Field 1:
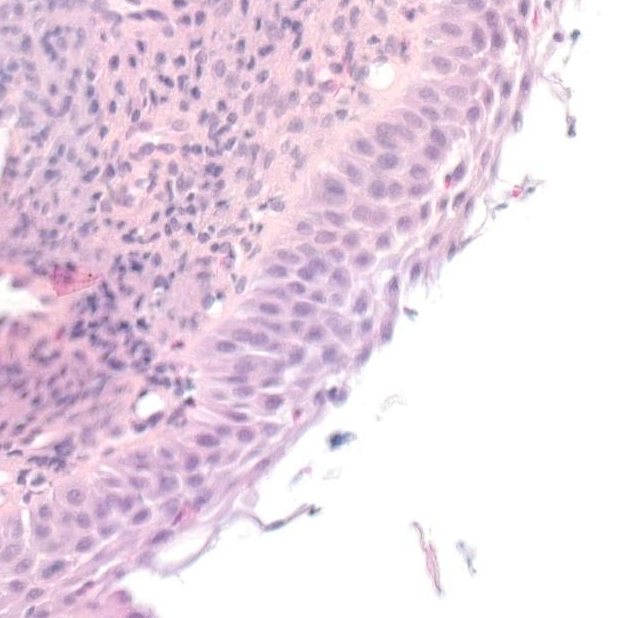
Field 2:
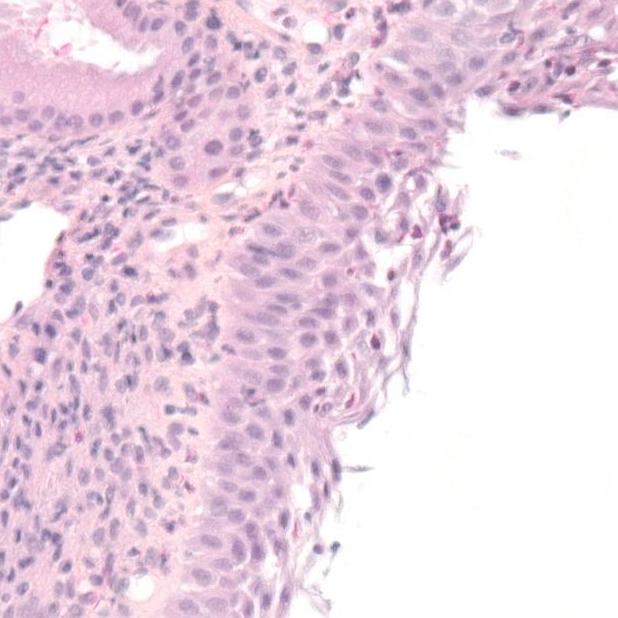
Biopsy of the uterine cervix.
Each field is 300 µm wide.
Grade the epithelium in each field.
Field 1: benign.
Field 2: benign.